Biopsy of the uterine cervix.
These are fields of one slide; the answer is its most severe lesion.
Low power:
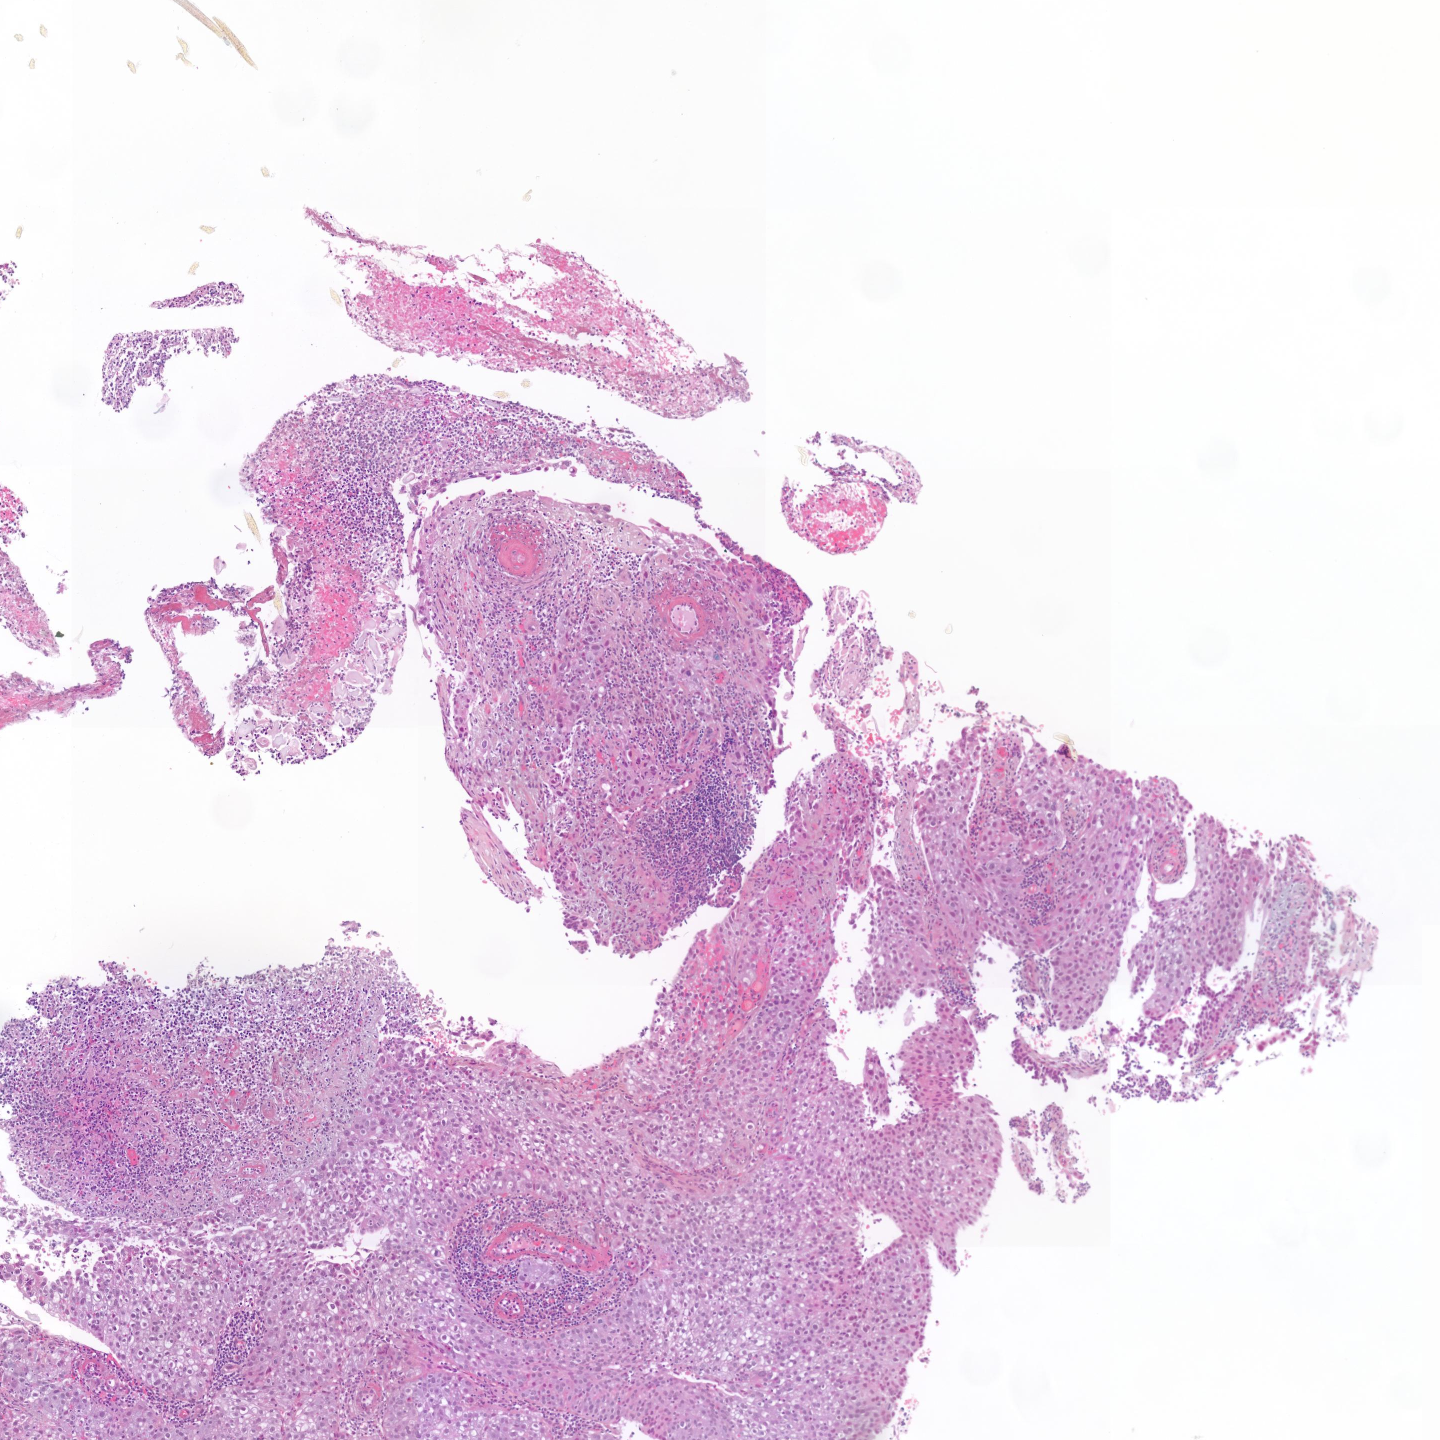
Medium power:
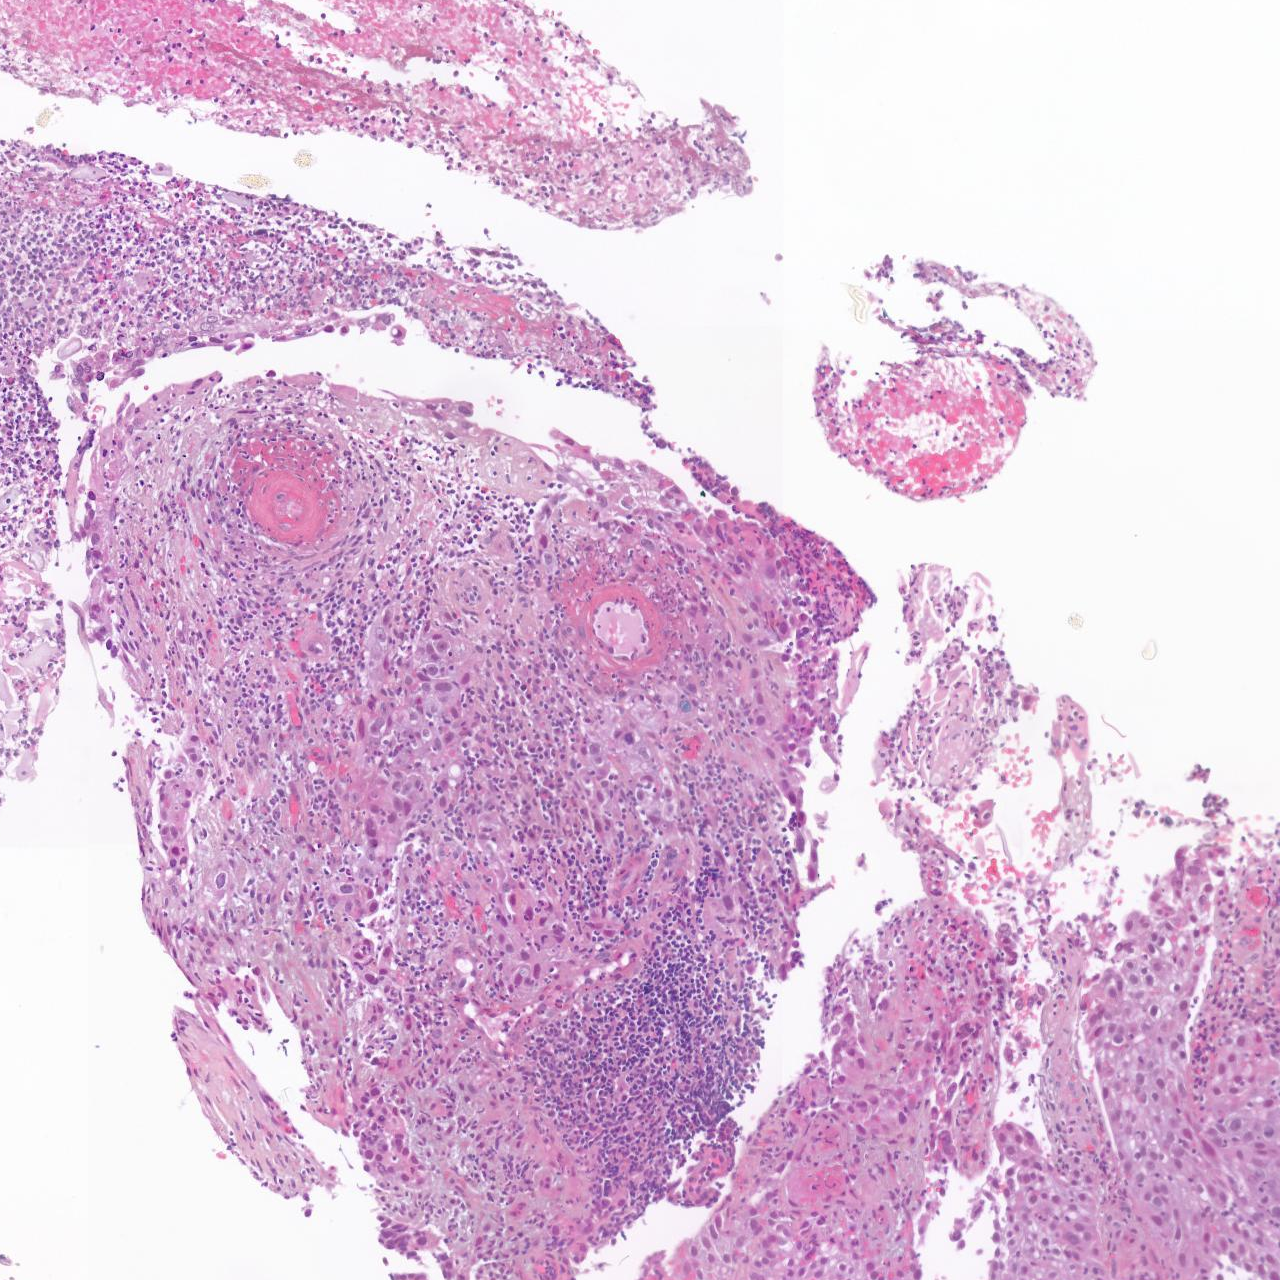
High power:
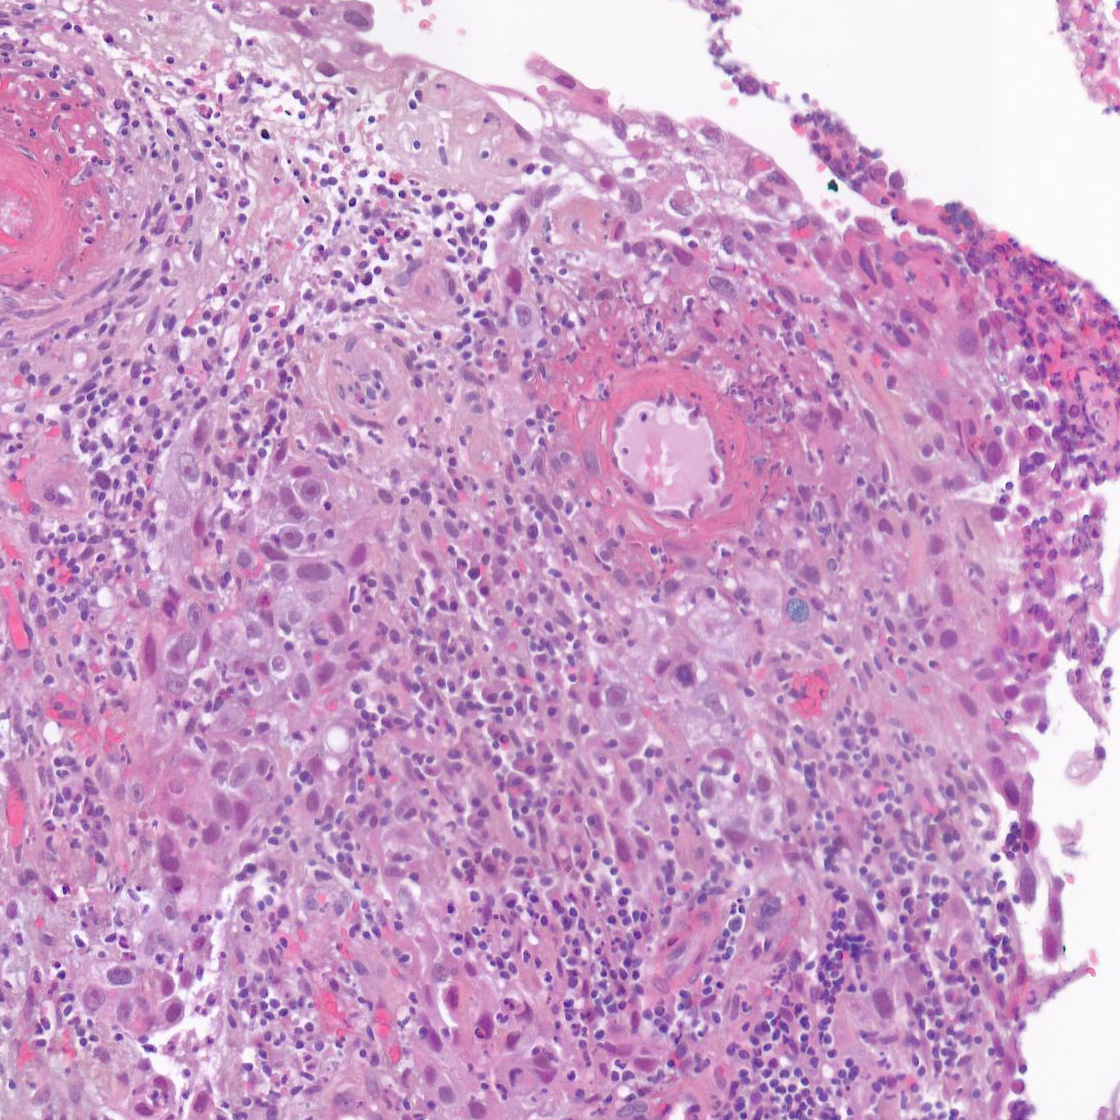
Slide grade: invasive squamous carcinoma.